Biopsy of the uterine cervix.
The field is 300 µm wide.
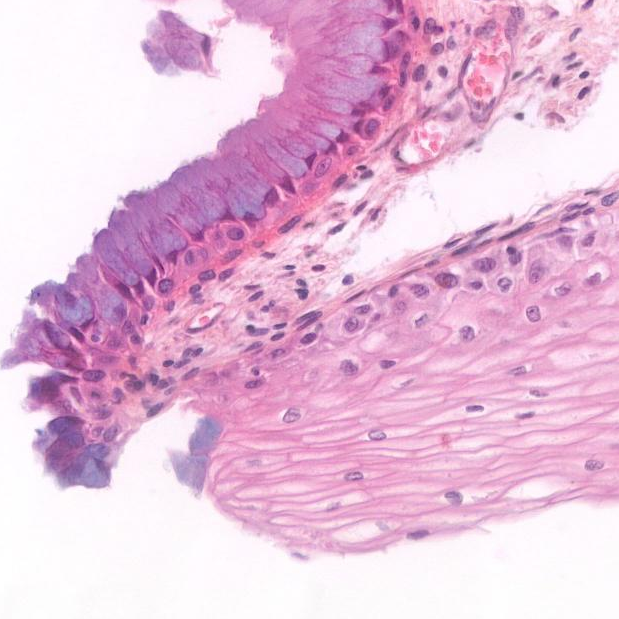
Benign.